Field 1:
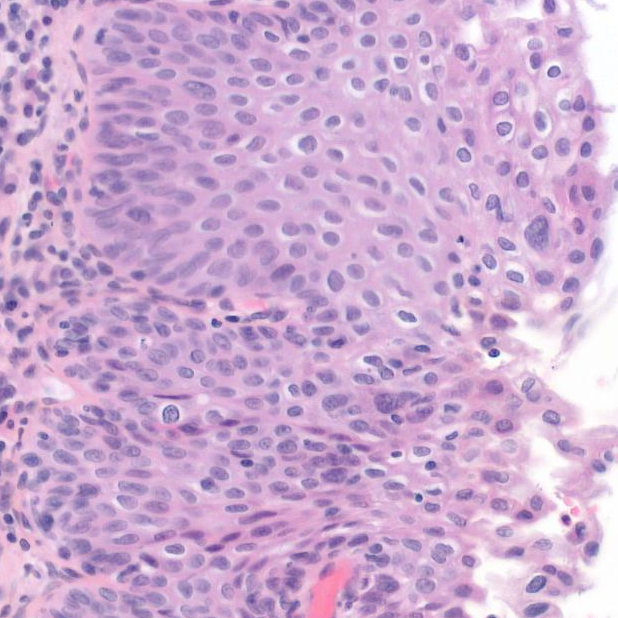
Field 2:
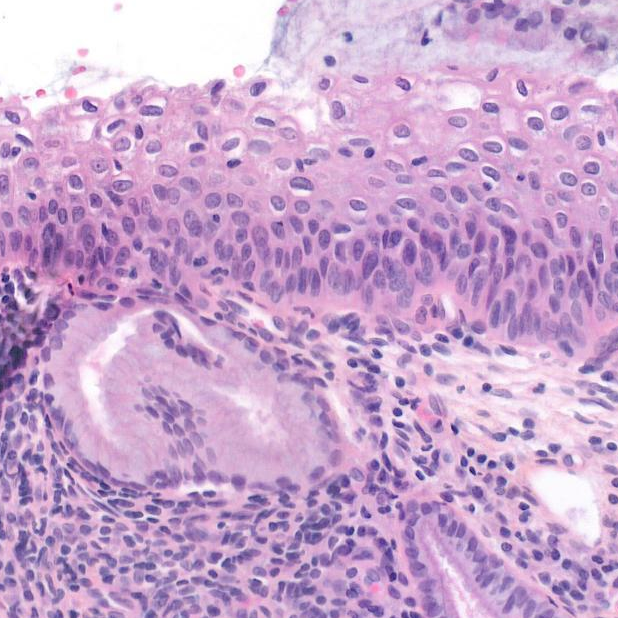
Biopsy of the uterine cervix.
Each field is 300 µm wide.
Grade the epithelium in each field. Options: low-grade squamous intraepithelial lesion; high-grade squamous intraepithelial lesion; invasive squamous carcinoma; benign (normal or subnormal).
Field 1: low-grade squamous intraepithelial lesion.
Field 2: low-grade squamous intraepithelial lesion.